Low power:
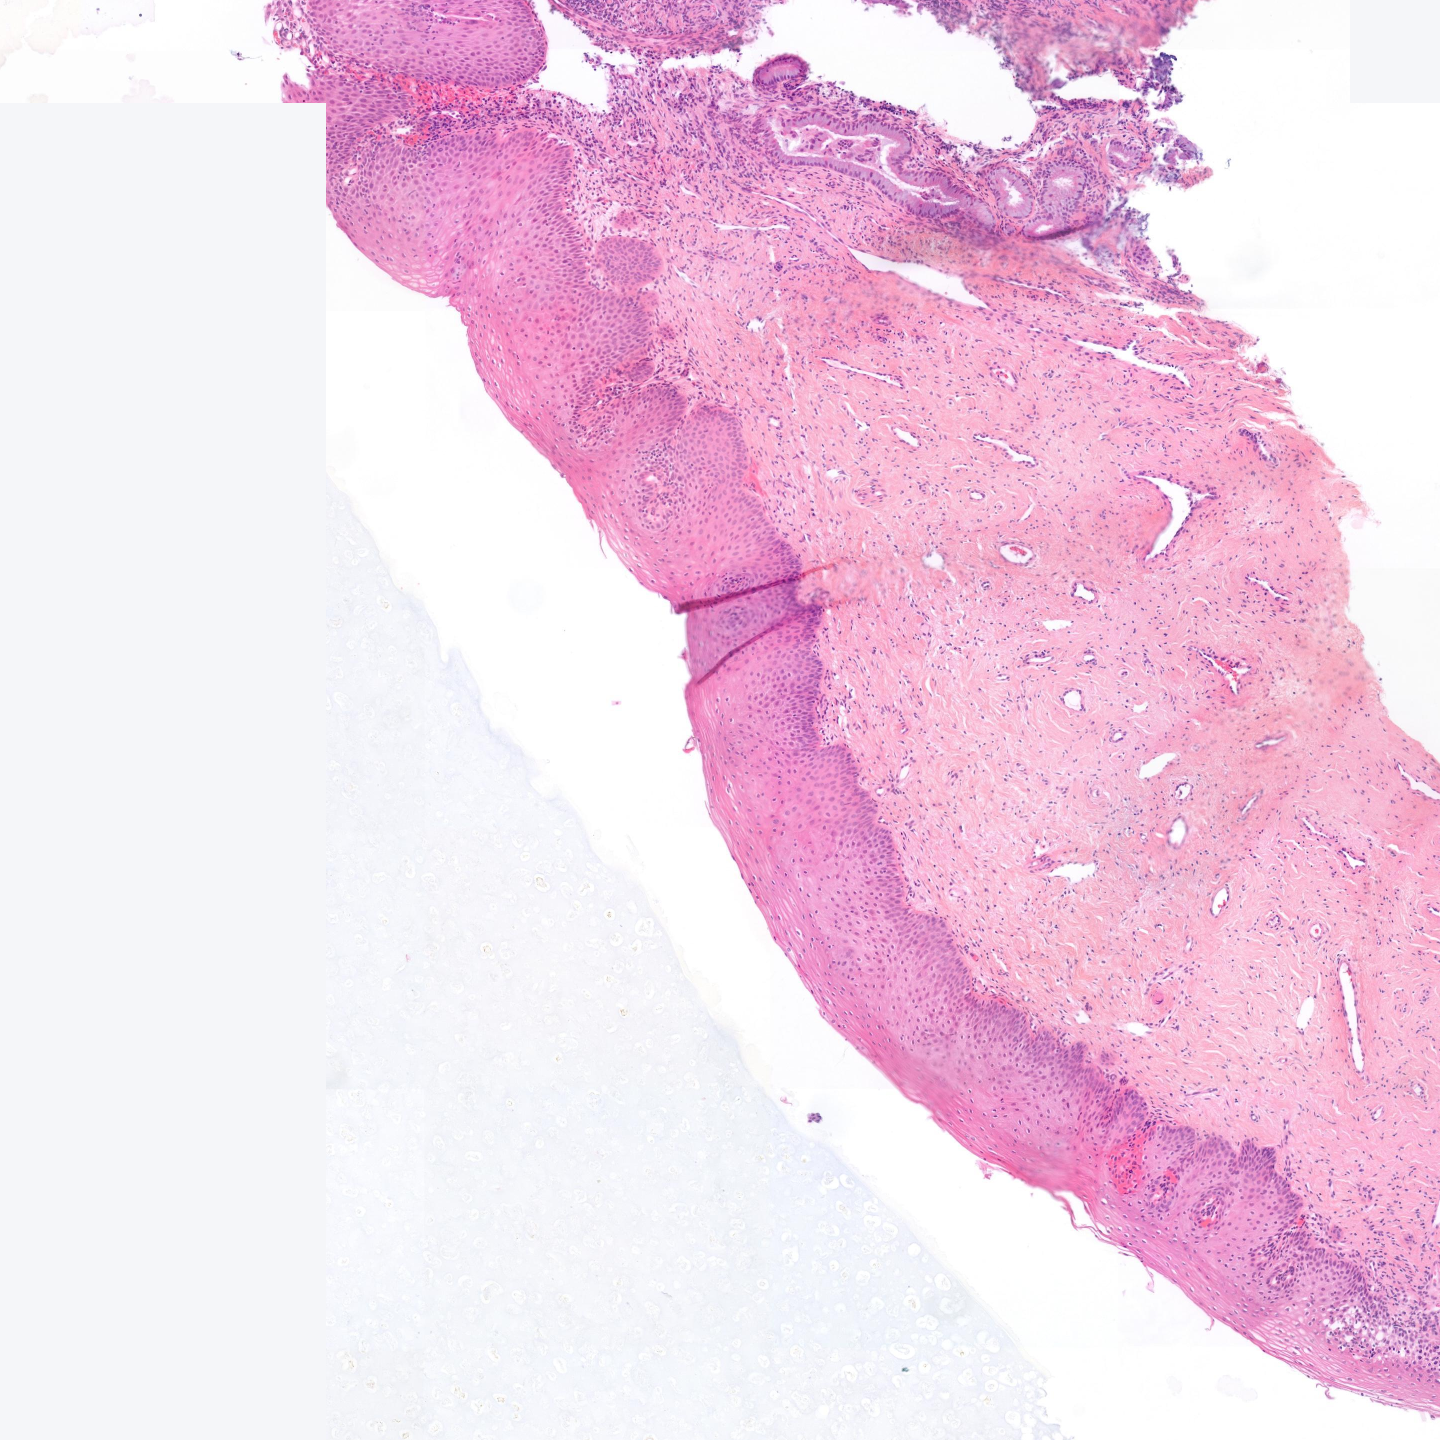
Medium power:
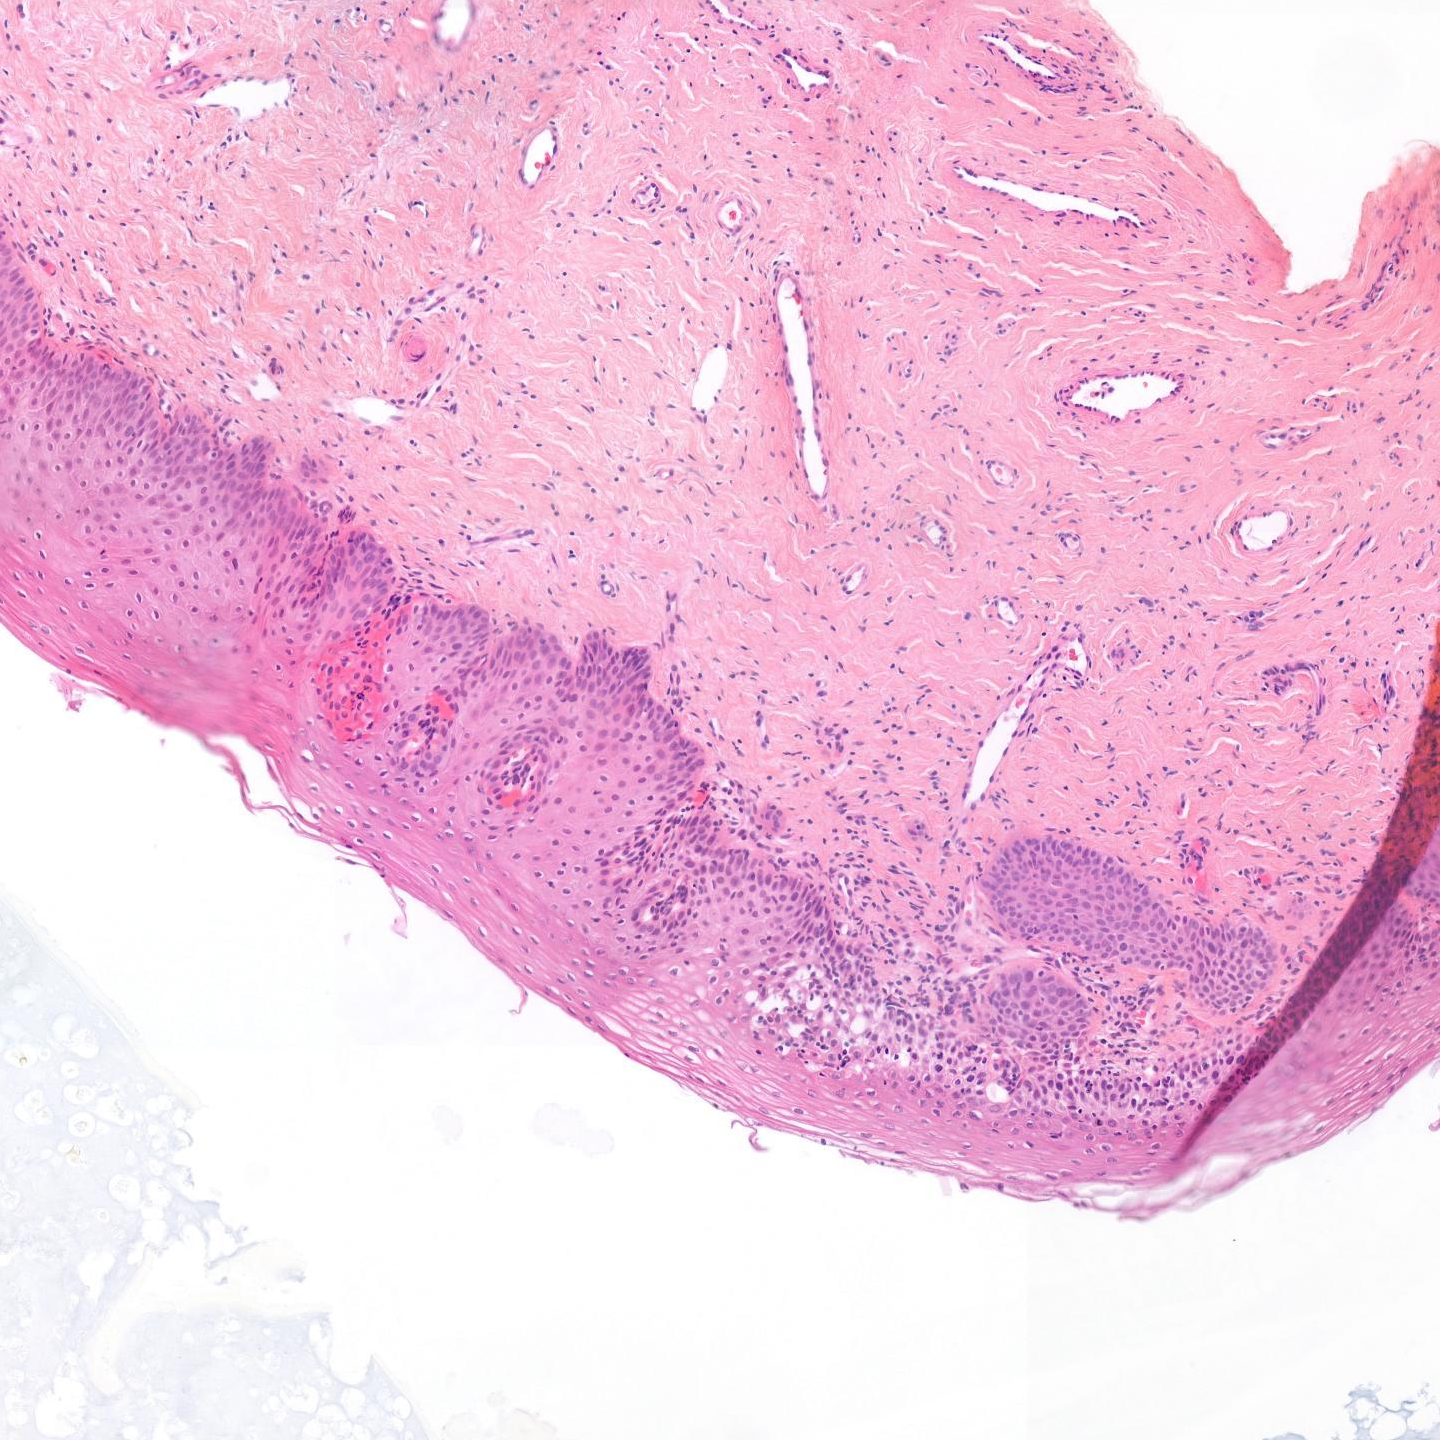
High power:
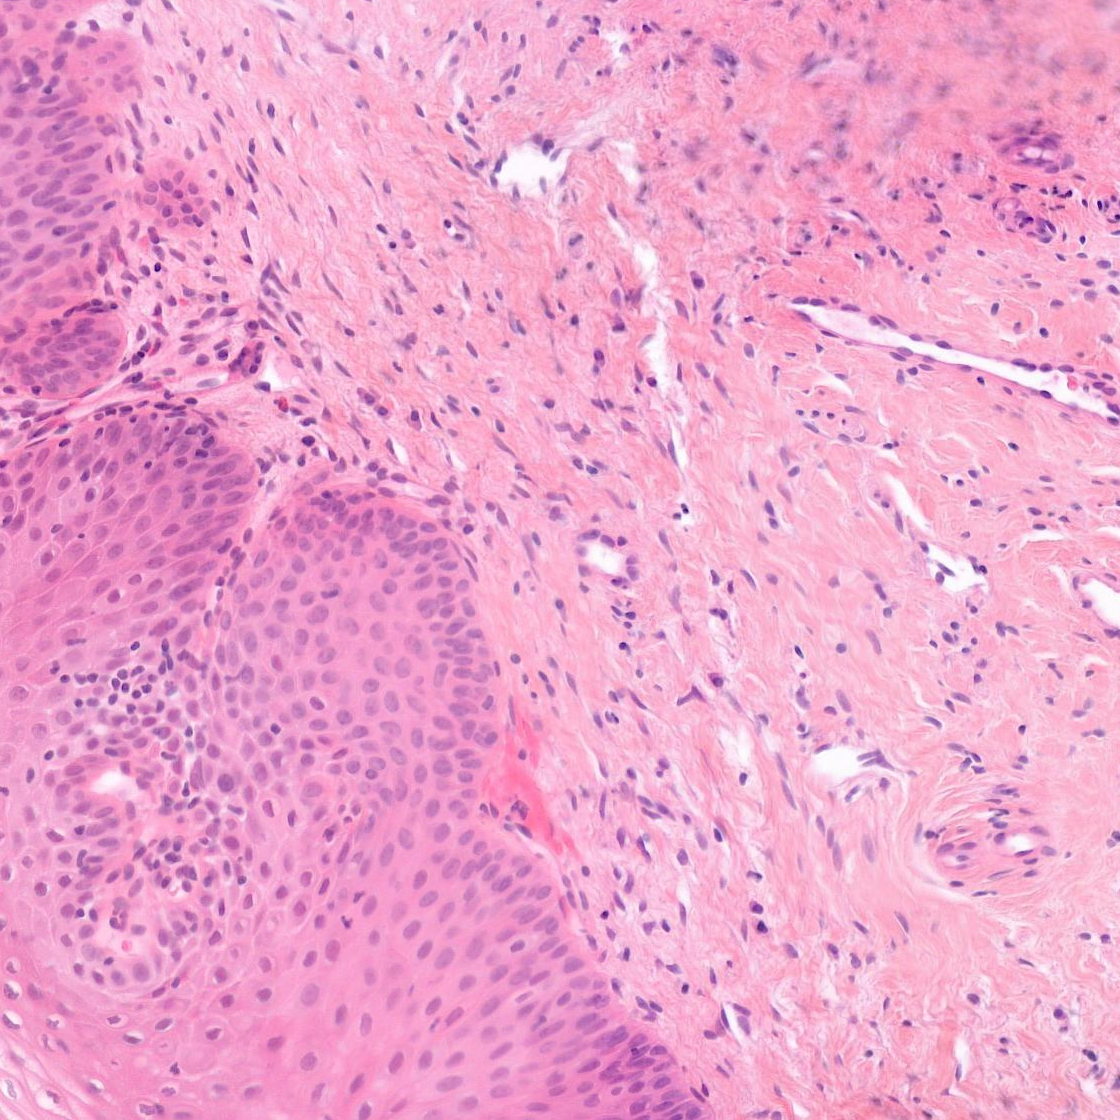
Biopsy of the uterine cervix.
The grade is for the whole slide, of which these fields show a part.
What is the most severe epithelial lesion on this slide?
Slide grade: benign (normal or subnormal).